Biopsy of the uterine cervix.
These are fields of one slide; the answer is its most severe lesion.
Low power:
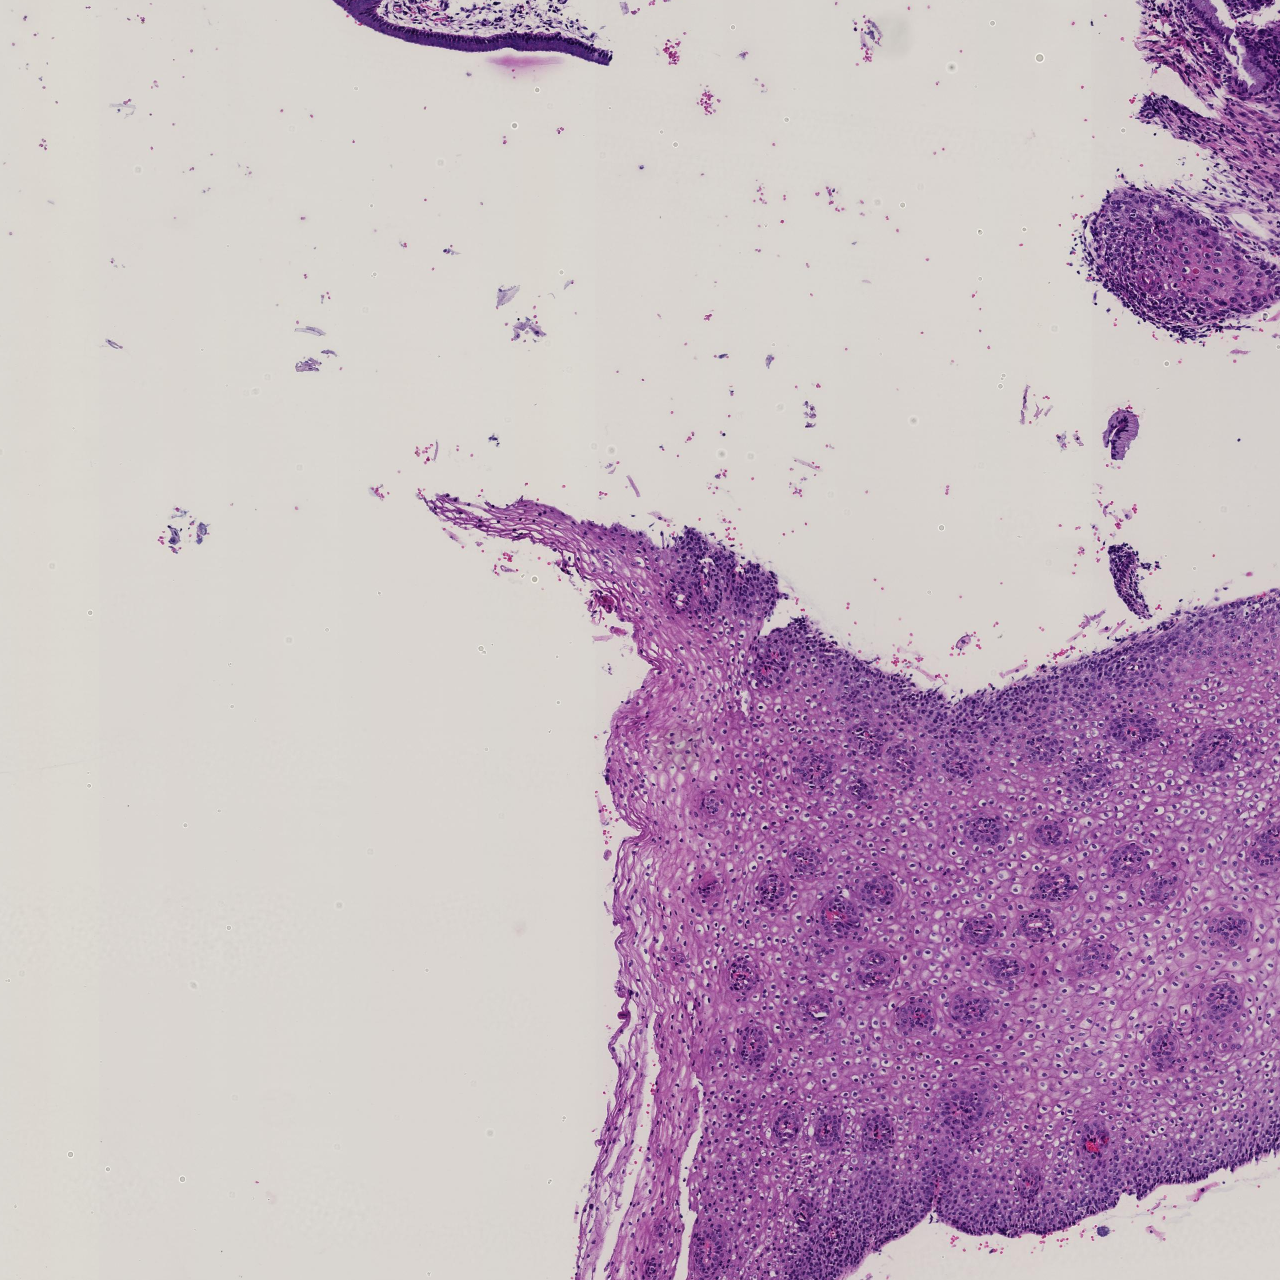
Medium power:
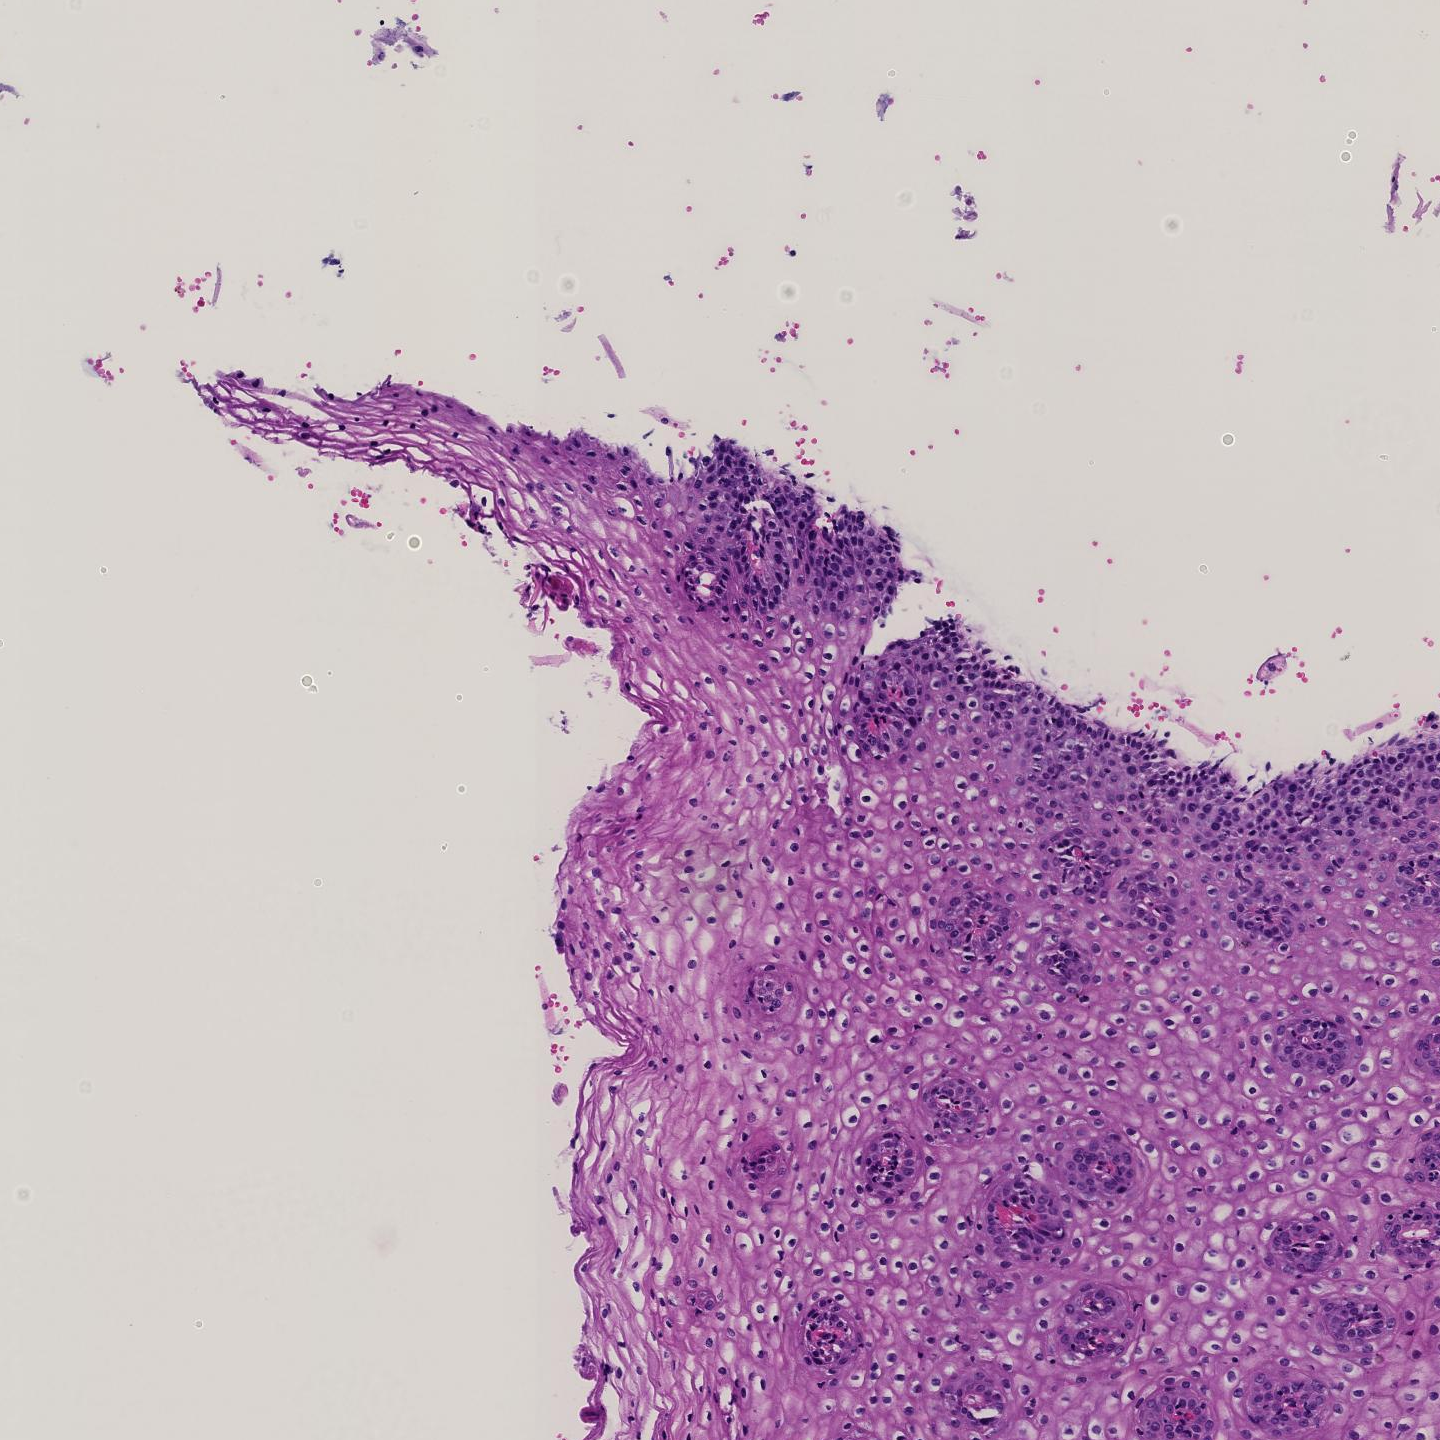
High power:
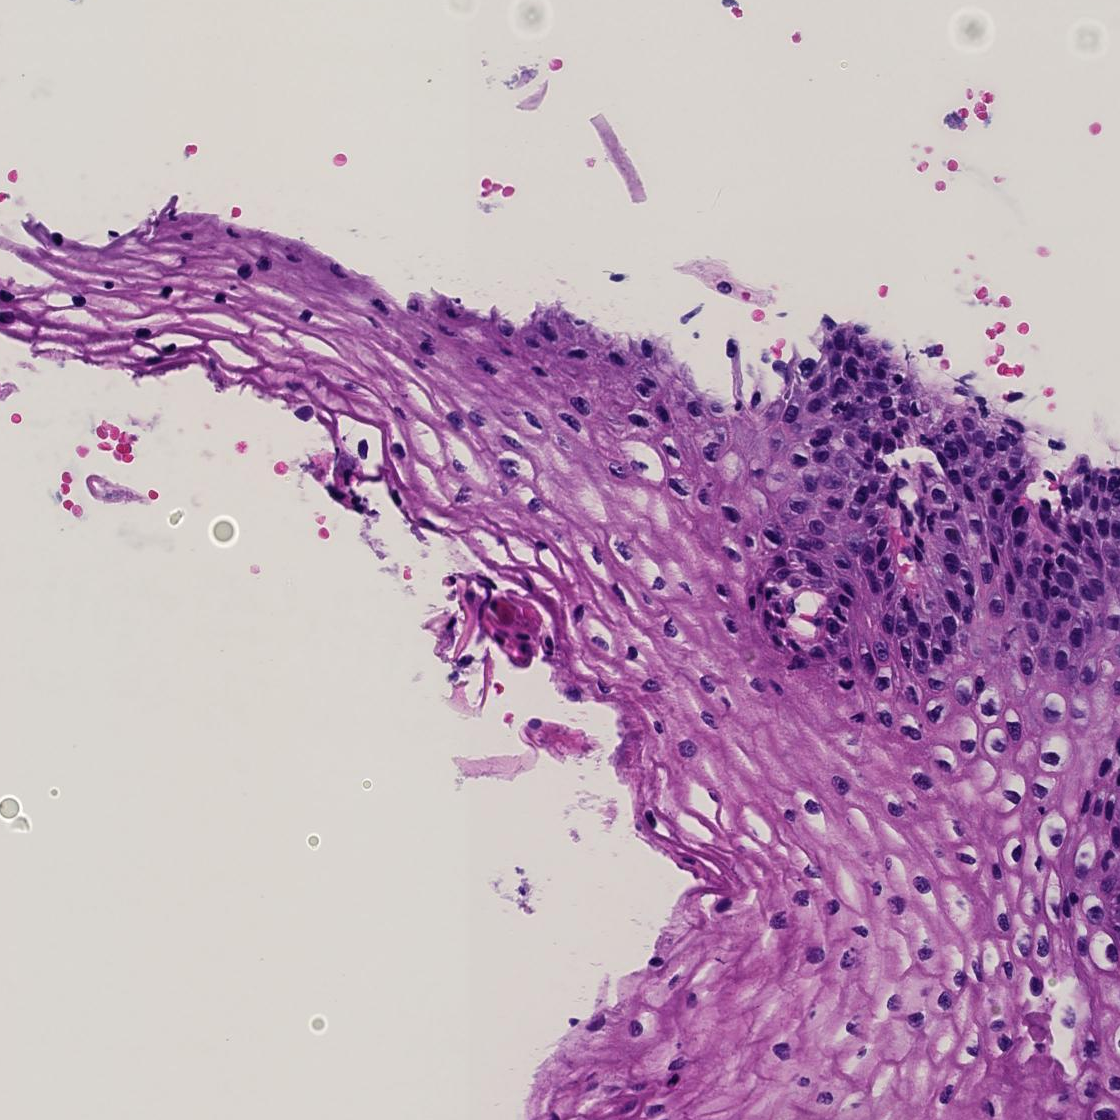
Slide grade: low-grade squamous intraepithelial lesion.